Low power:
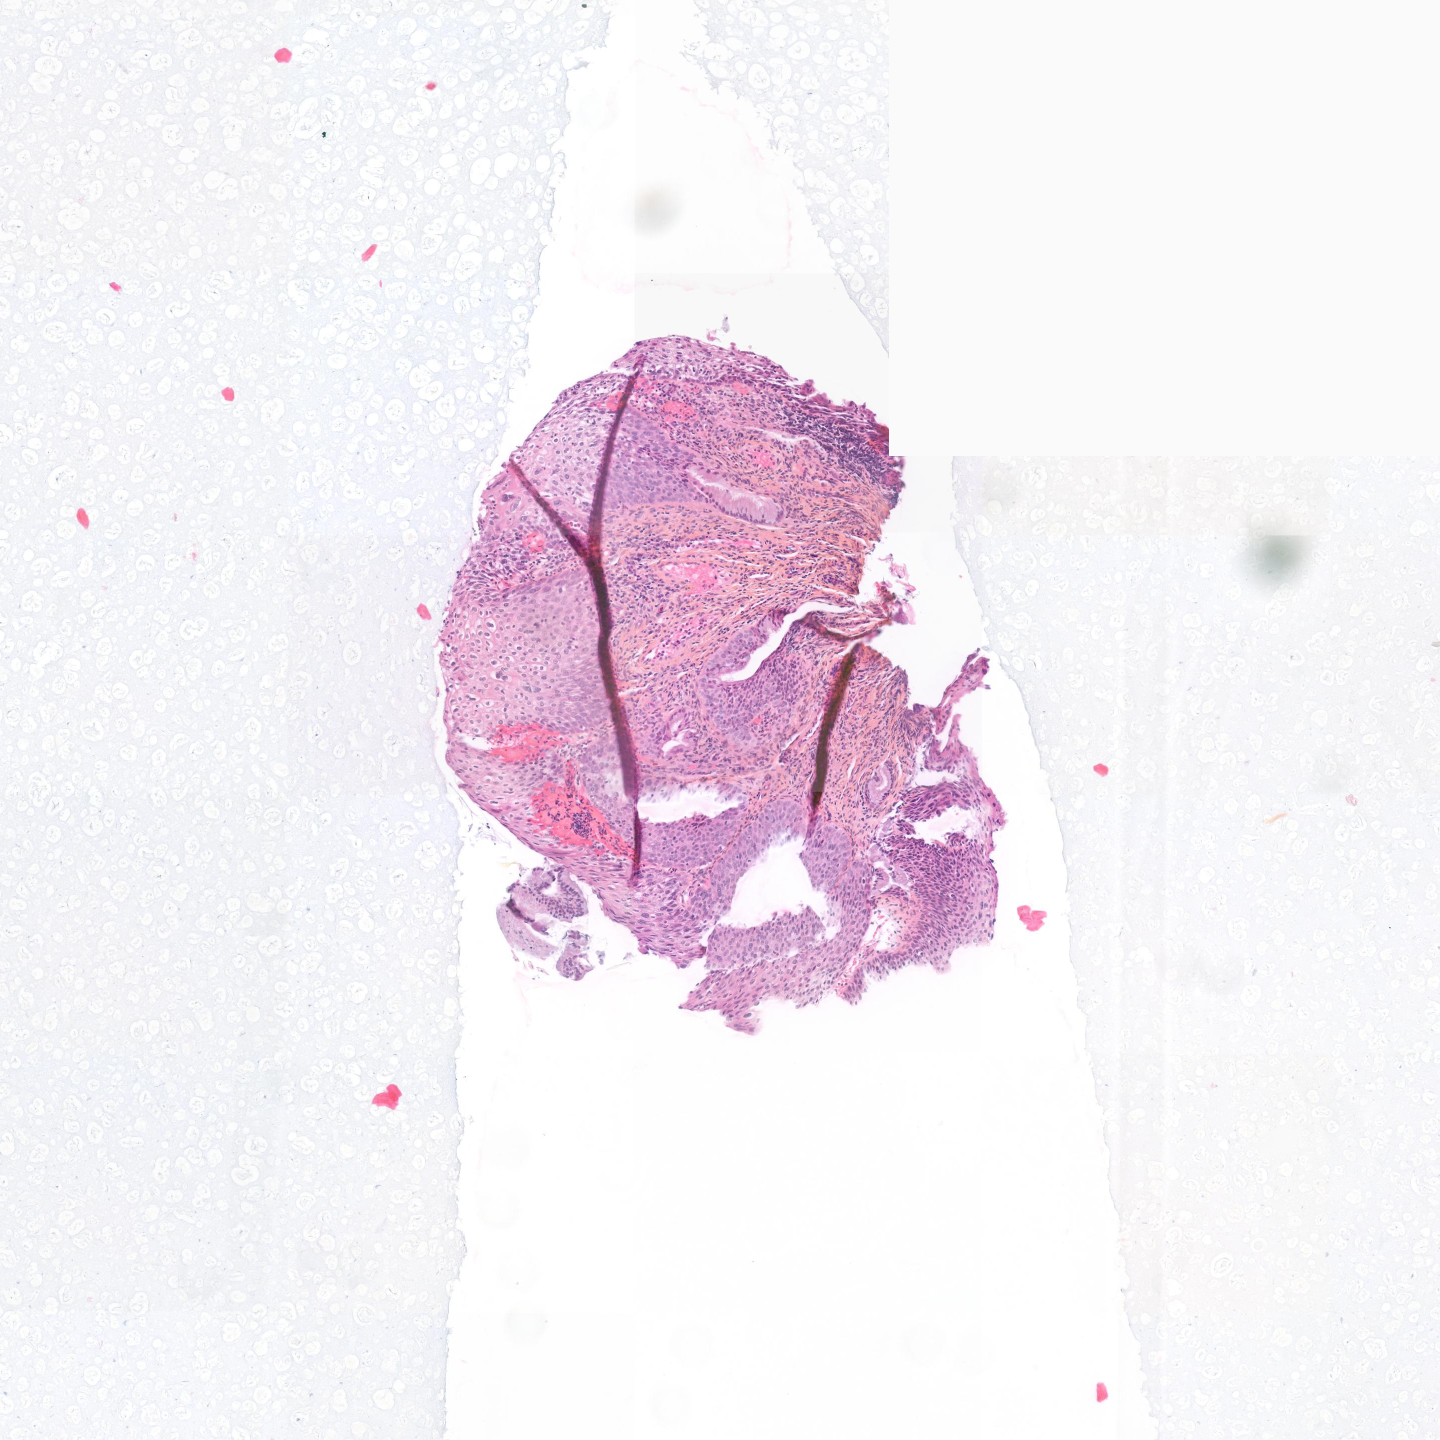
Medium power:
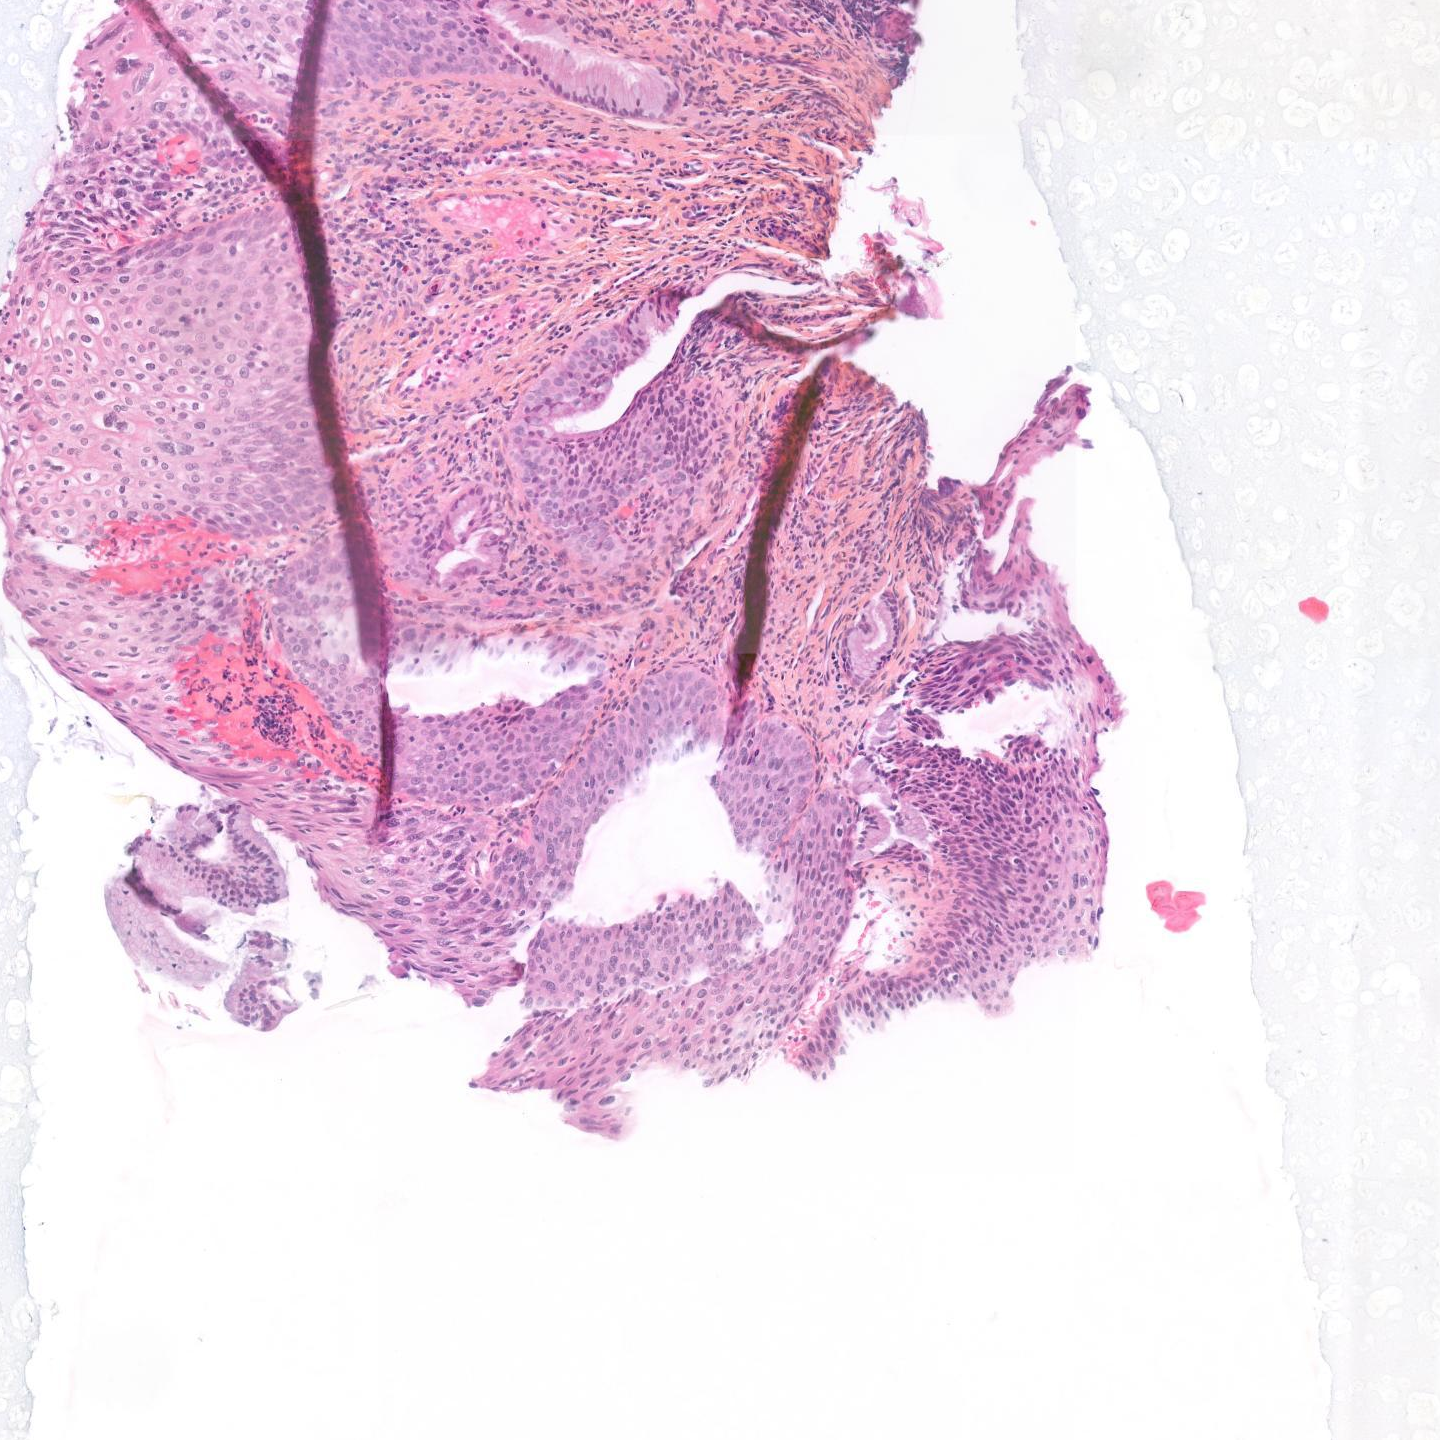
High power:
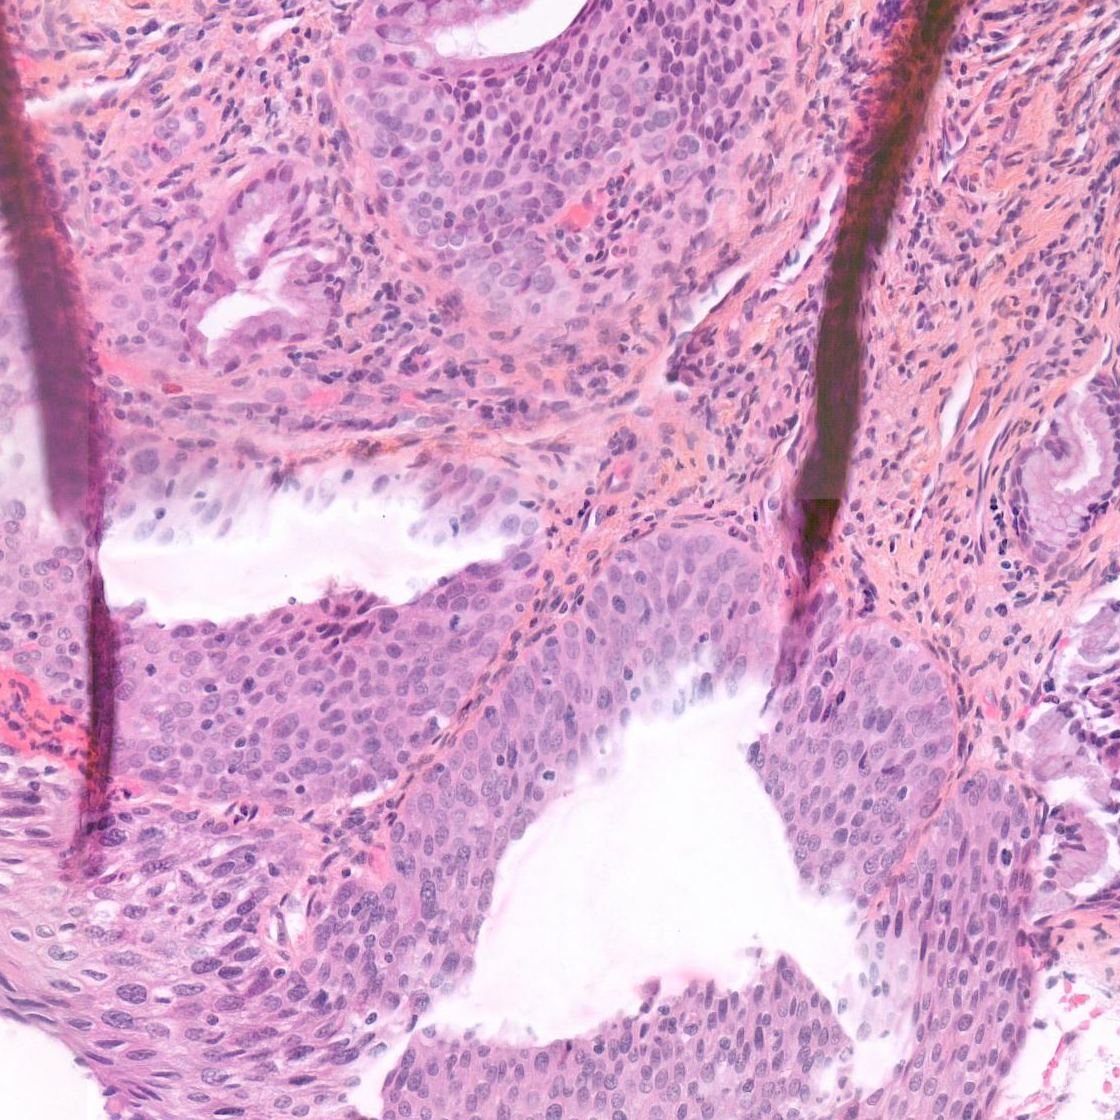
Biopsy of the uterine cervix.
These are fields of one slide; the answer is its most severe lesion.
HSIL (high-grade squamous intraepithelial lesion).